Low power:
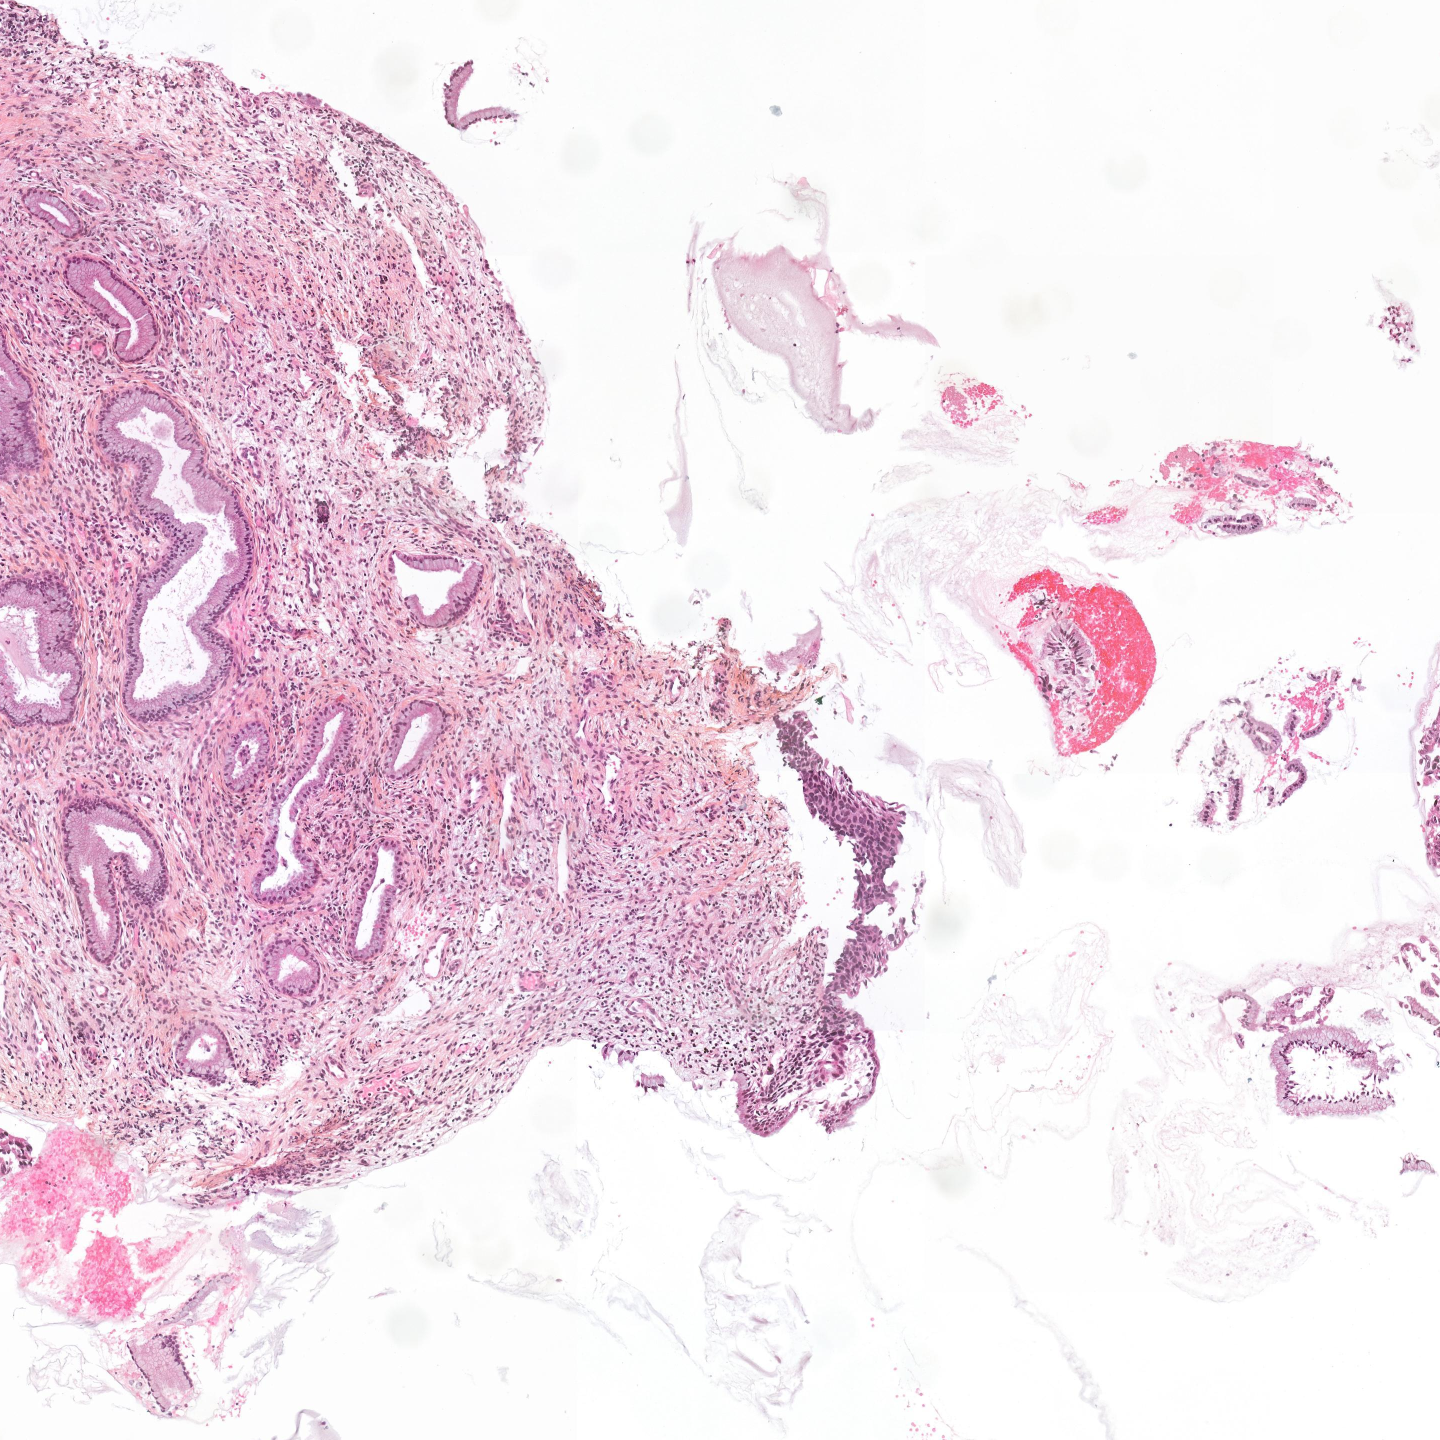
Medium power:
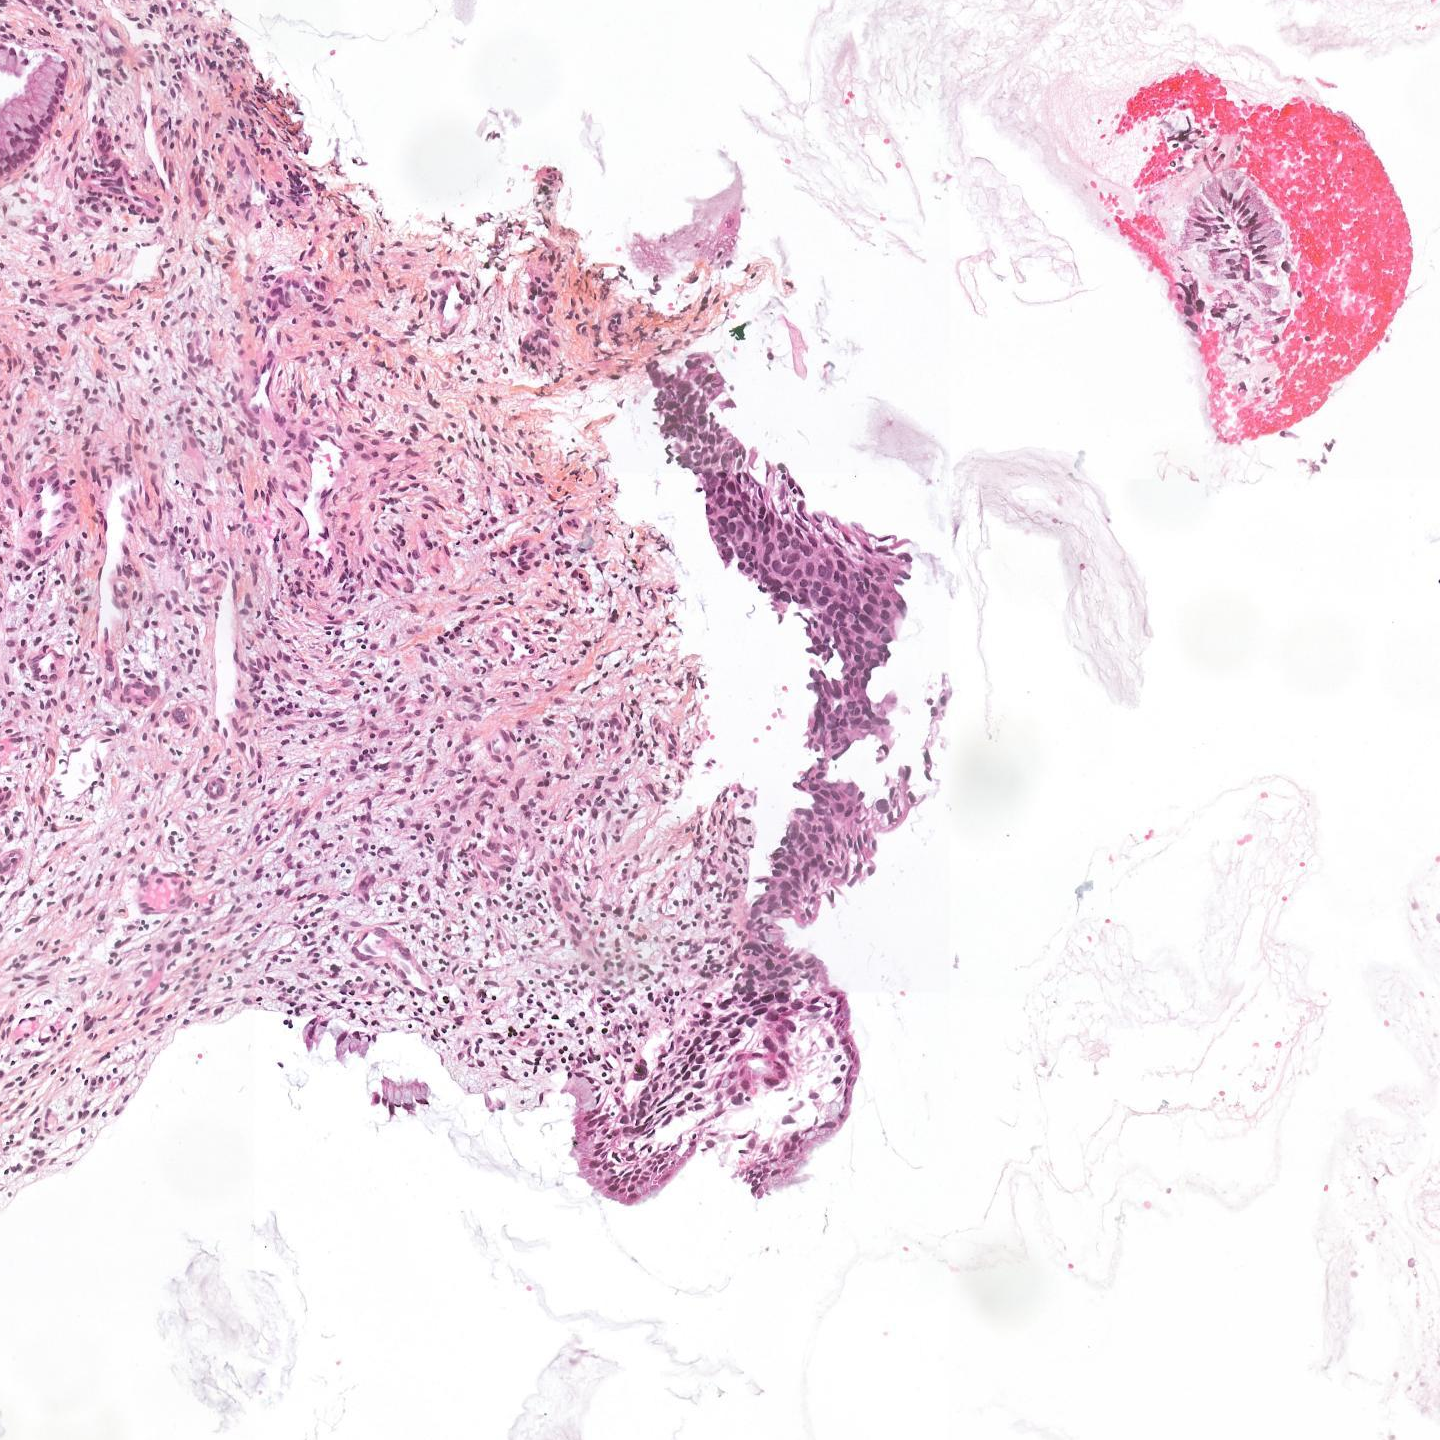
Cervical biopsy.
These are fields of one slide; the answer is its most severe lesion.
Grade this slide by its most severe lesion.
HSIL (high-grade squamous intraepithelial lesion).